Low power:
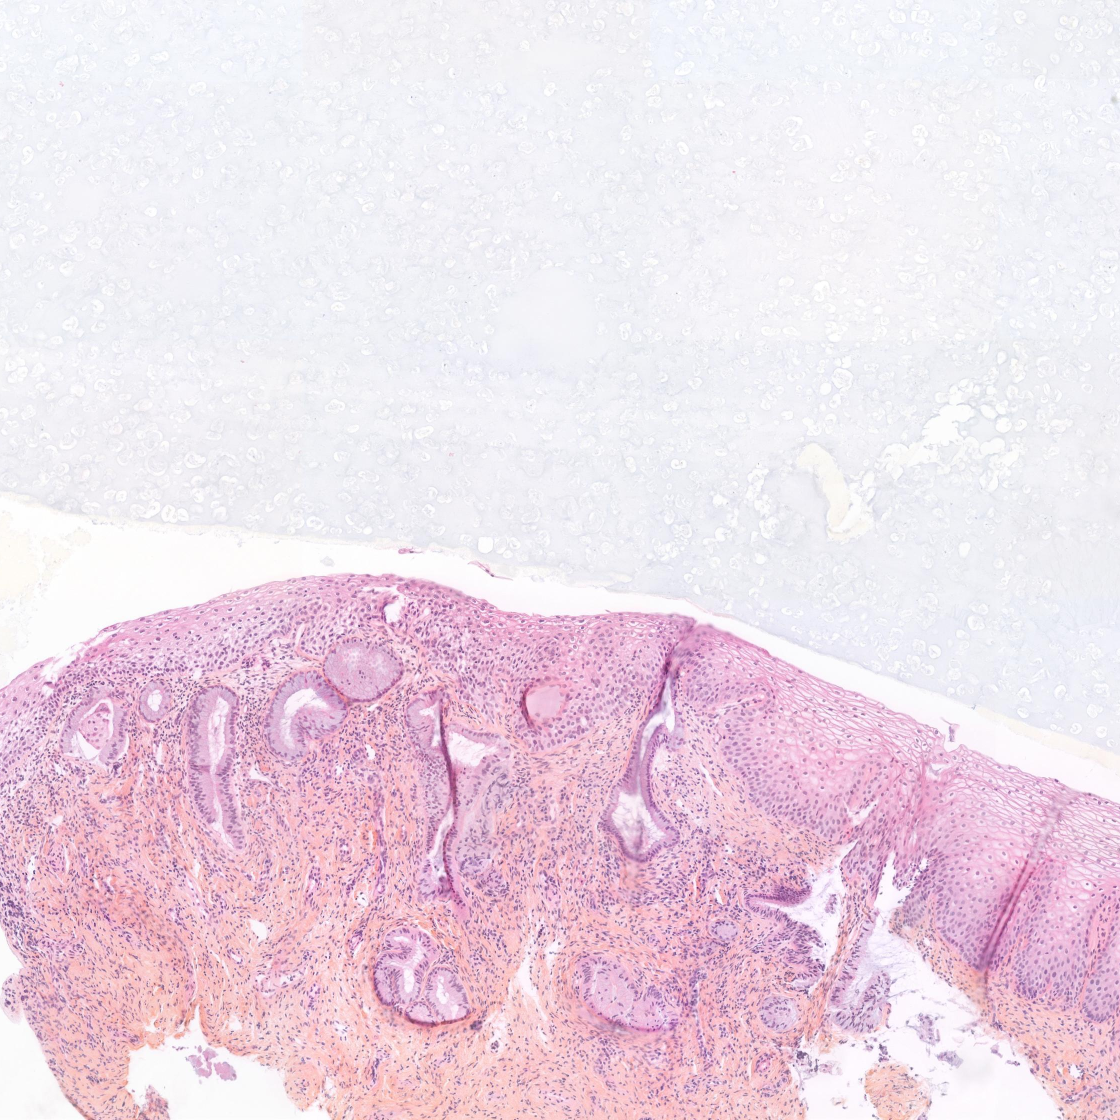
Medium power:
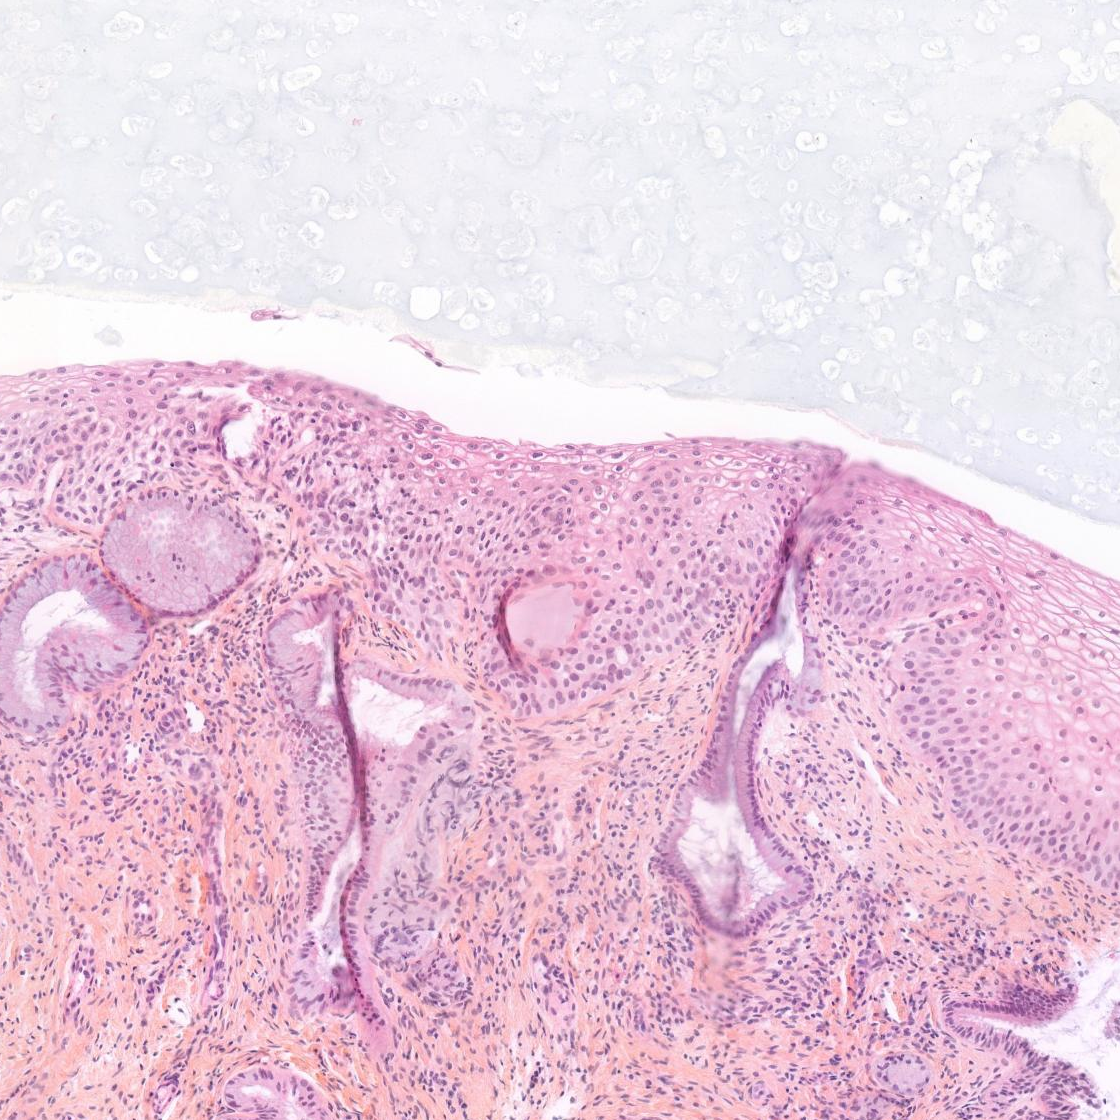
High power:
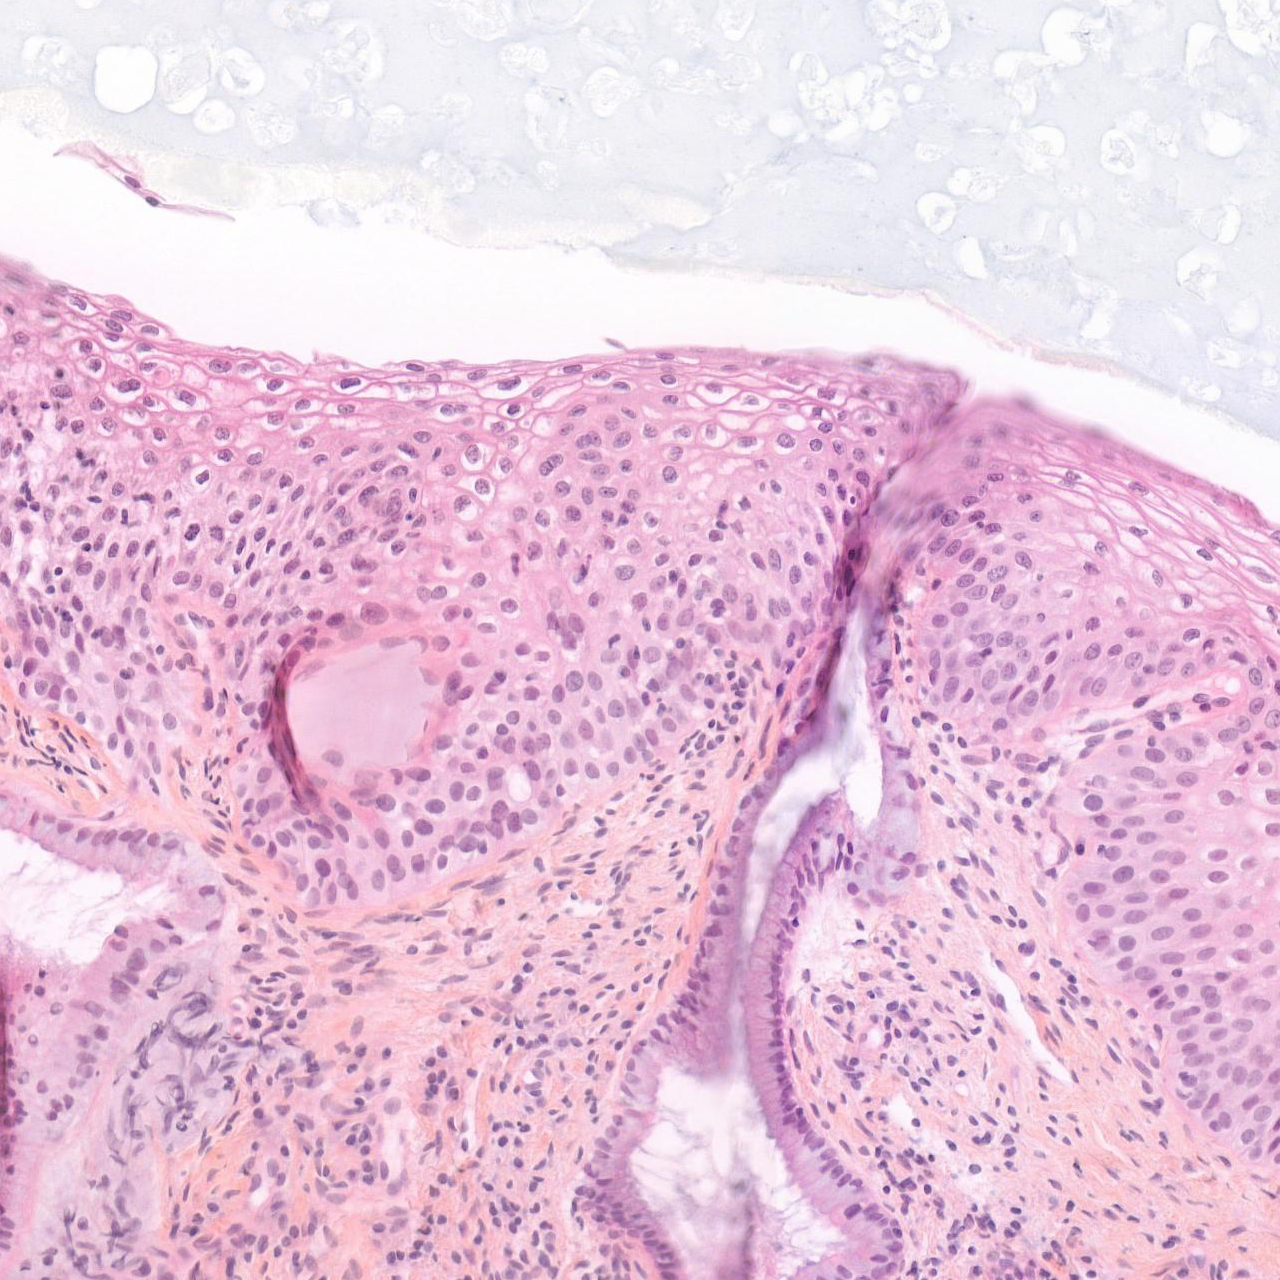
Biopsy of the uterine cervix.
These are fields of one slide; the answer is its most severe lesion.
Most severe finding on the slide: low-grade squamous intraepithelial lesion.